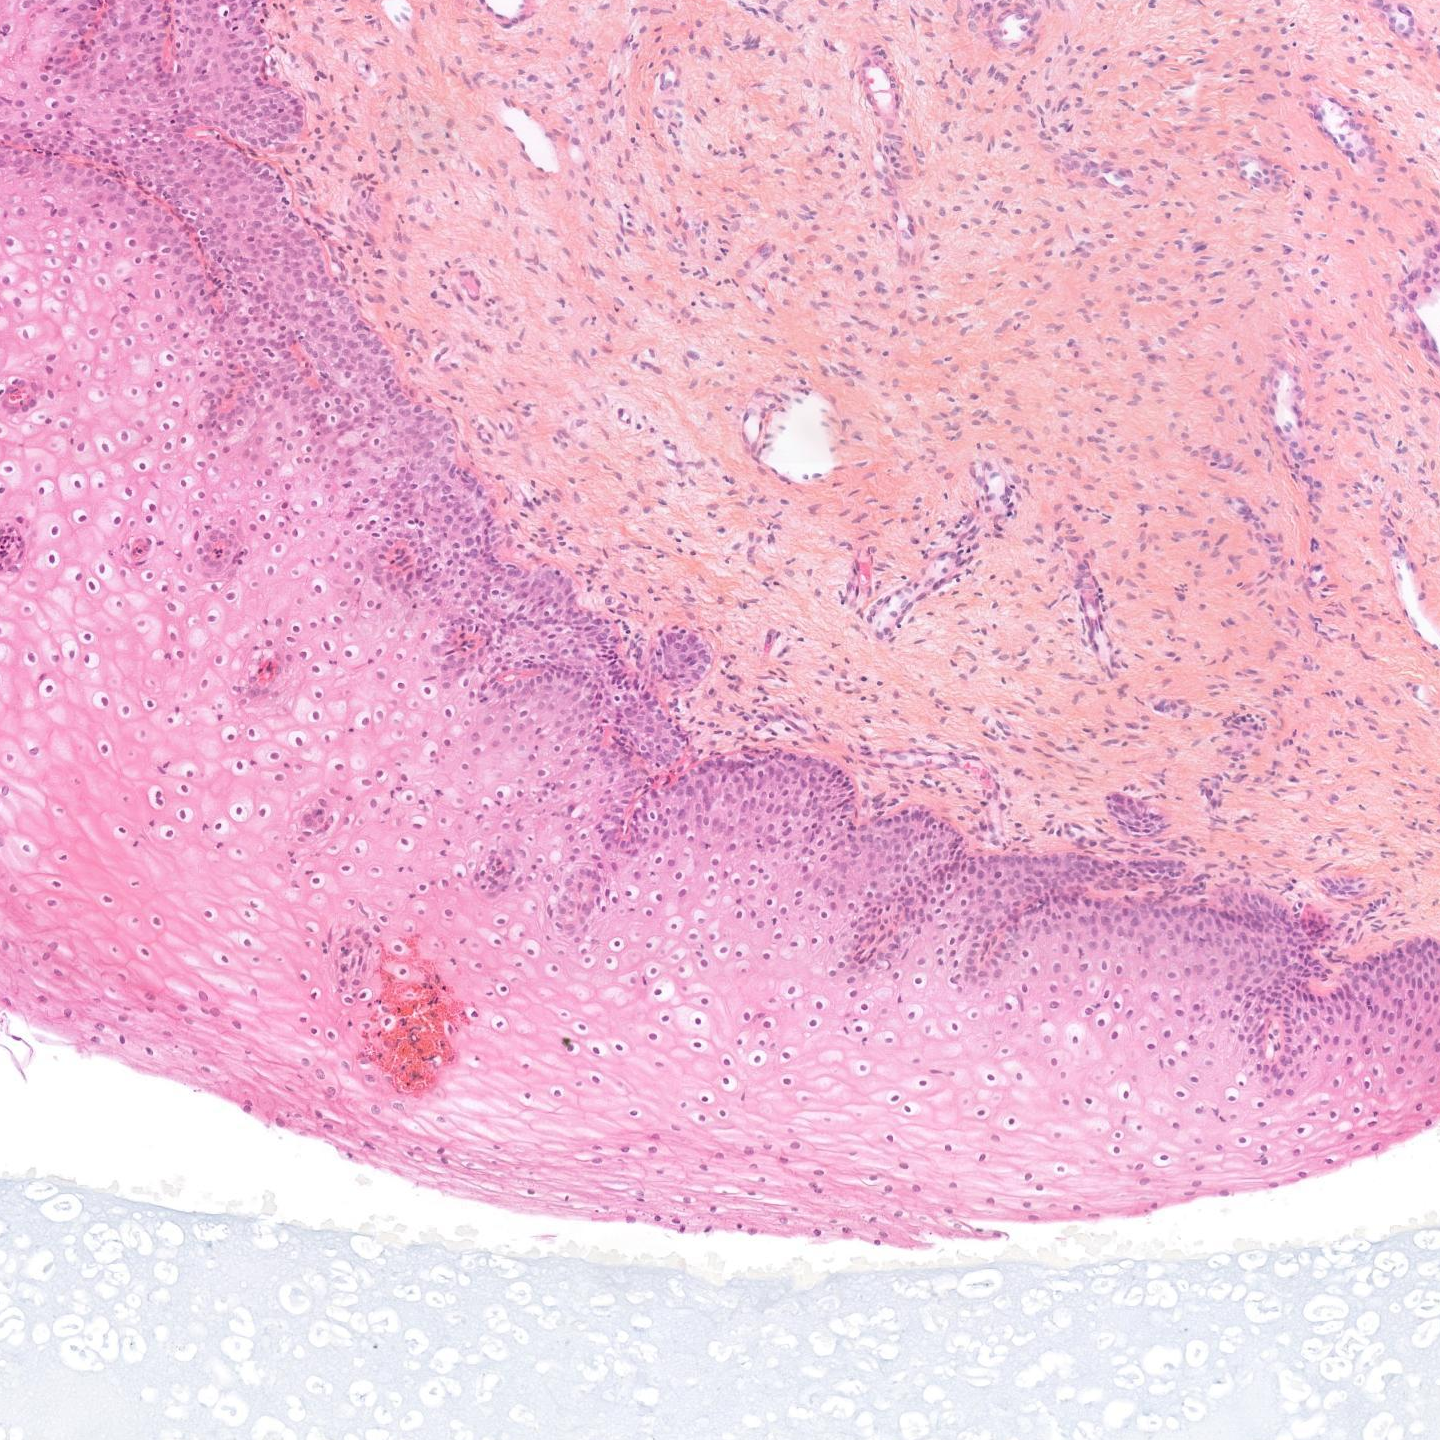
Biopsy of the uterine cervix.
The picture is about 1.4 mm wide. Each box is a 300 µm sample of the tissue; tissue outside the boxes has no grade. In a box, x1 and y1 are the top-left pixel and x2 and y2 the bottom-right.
Benign: x1=115 y1=197 x2=425 y2=506; x1=475 y1=581 x2=784 y2=891; x1=1050 y1=809 x2=1359 y2=1119